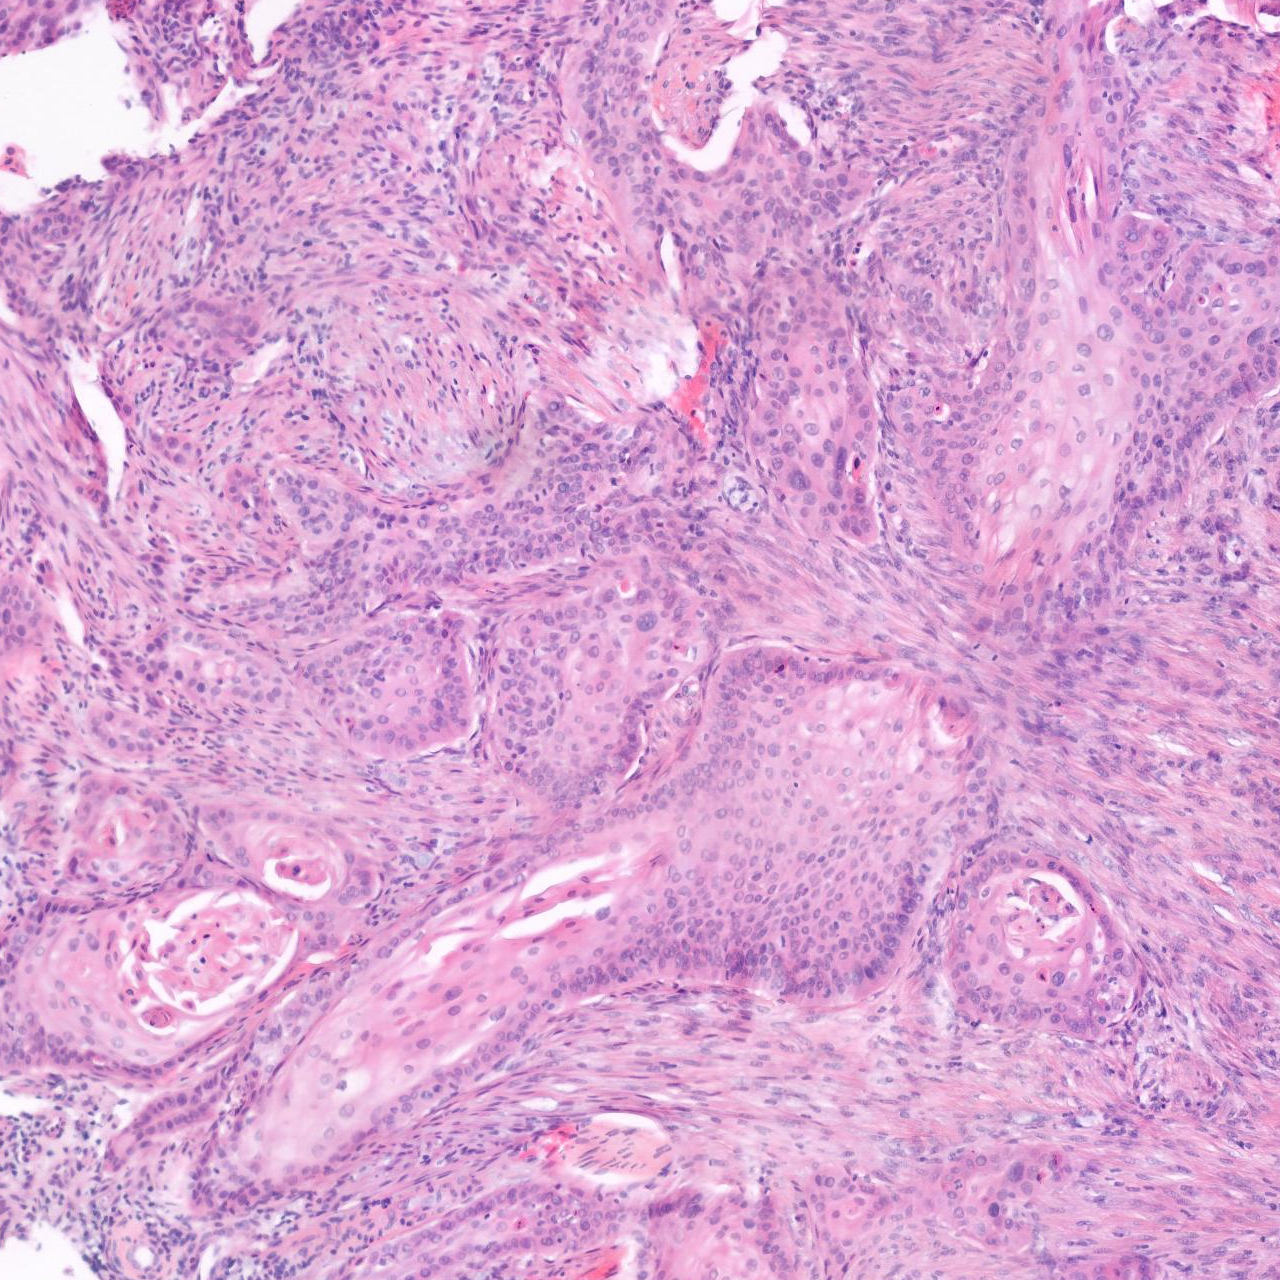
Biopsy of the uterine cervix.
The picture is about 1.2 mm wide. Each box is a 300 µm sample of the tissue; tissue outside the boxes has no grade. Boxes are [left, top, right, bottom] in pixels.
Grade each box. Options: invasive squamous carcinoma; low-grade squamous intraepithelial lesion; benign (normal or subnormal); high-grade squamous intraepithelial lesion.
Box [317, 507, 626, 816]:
Invasive squamous carcinoma.
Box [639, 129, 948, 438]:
Invasive squamous carcinoma.